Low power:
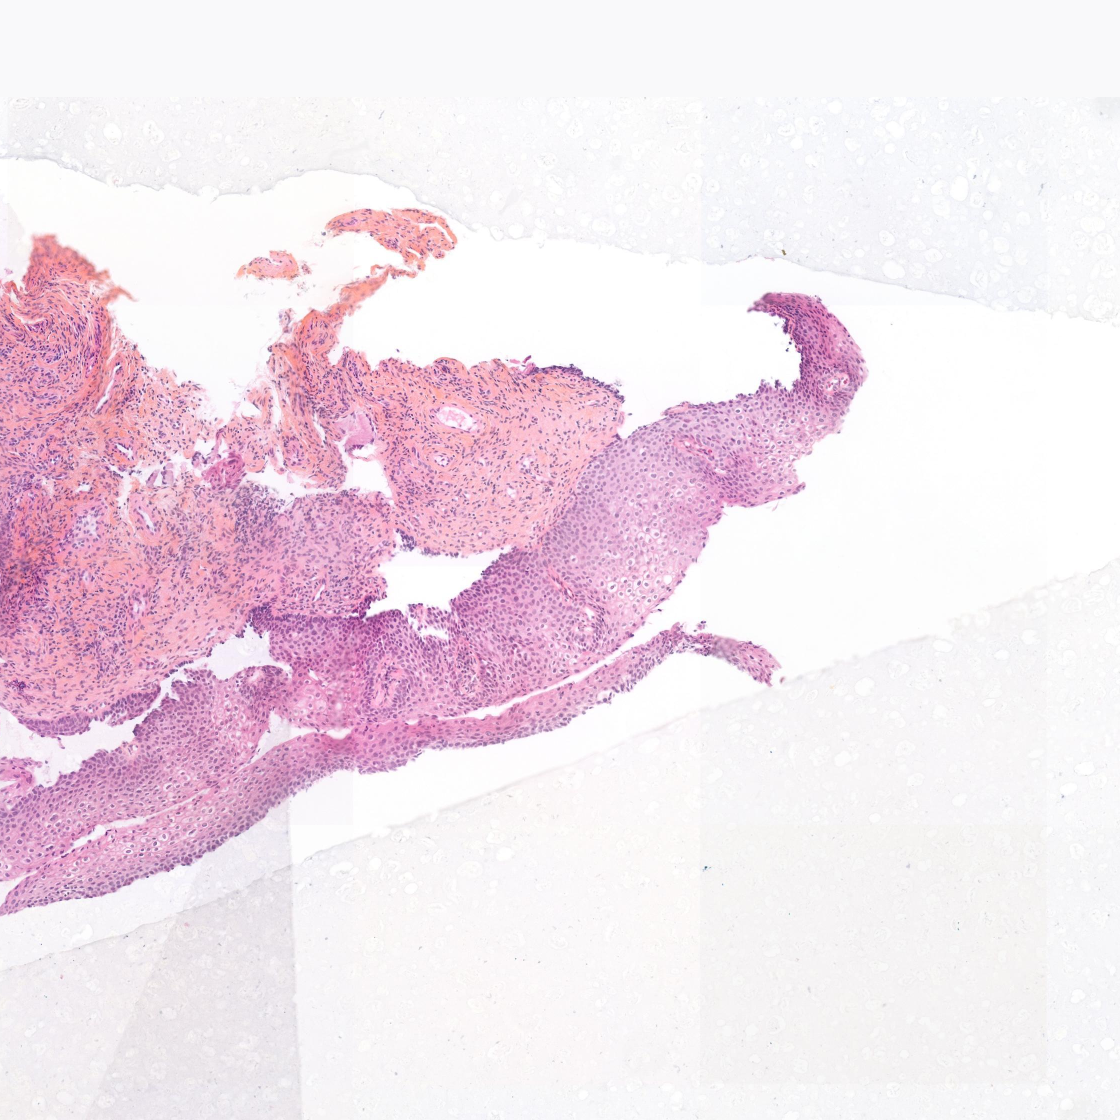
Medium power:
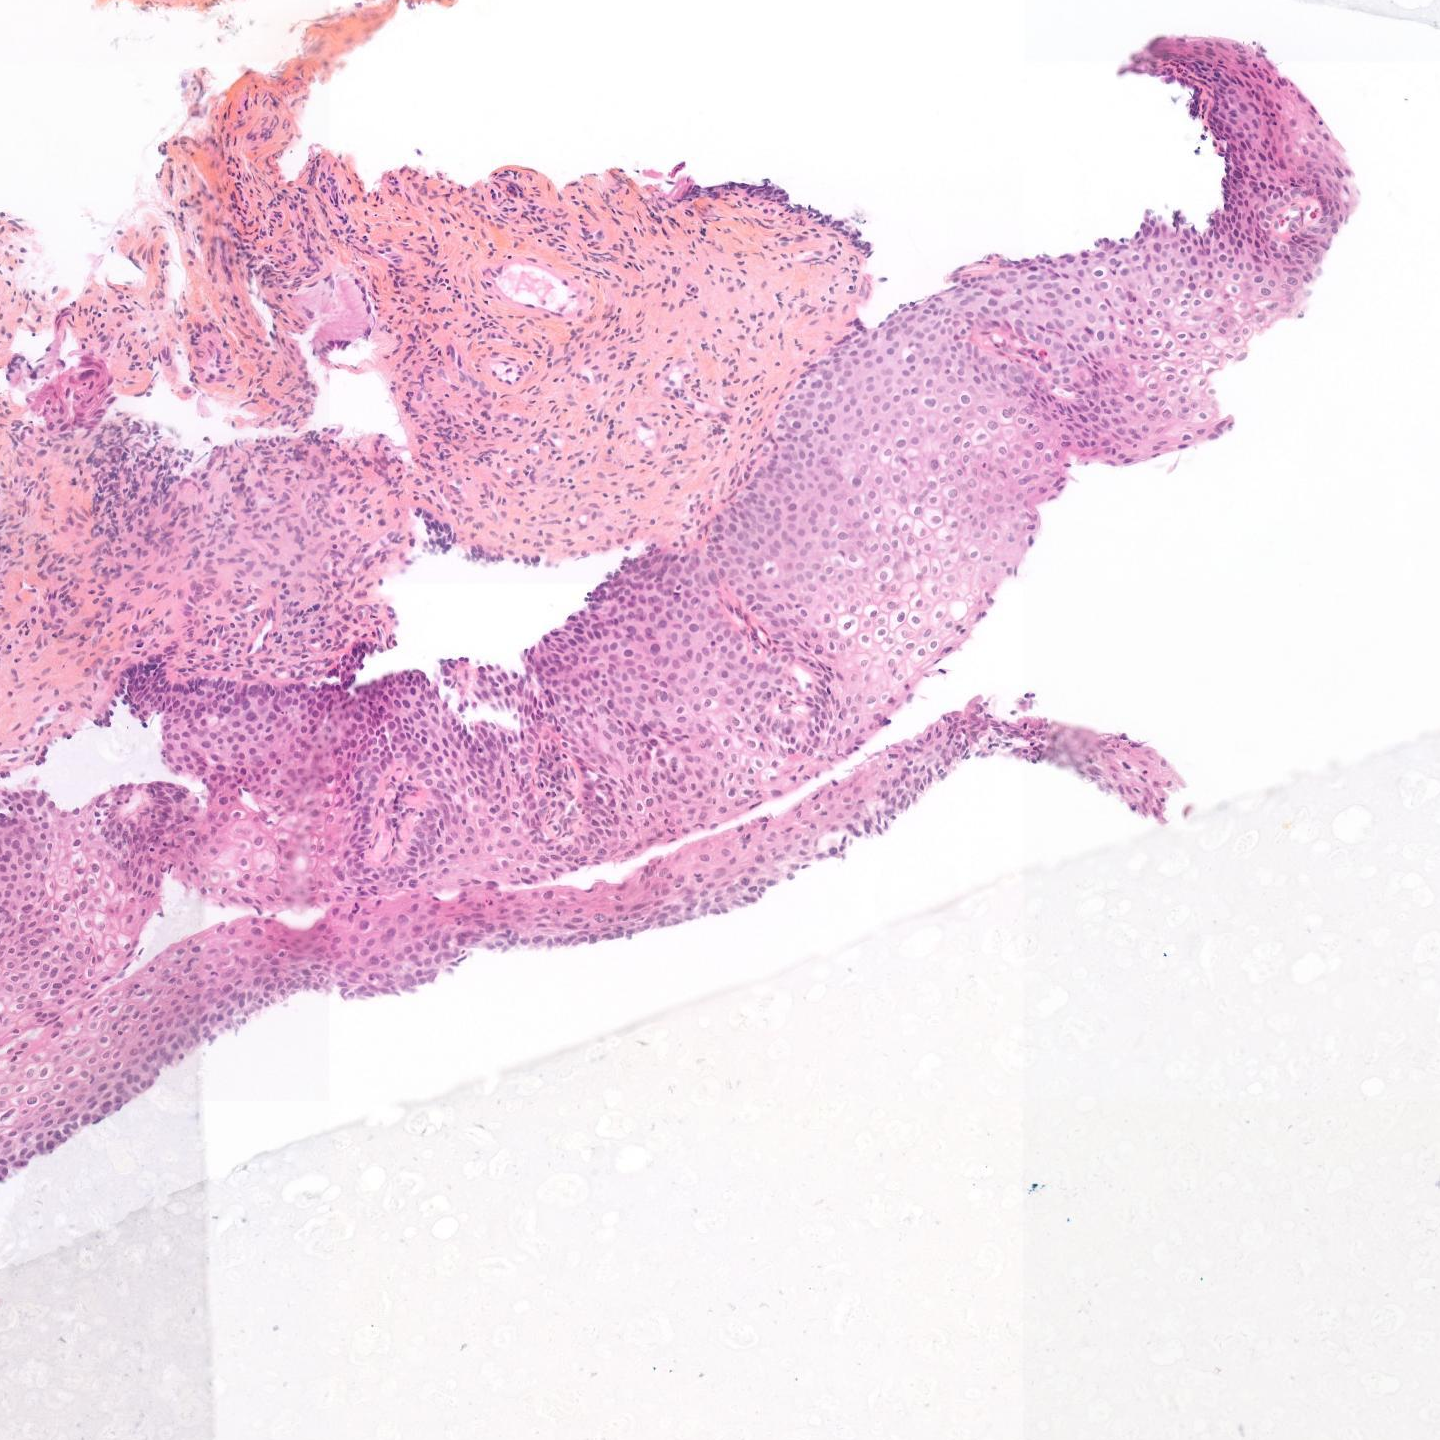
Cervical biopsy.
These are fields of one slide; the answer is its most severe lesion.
Most severe finding on the slide: LSIL (low-grade squamous intraepithelial lesion).